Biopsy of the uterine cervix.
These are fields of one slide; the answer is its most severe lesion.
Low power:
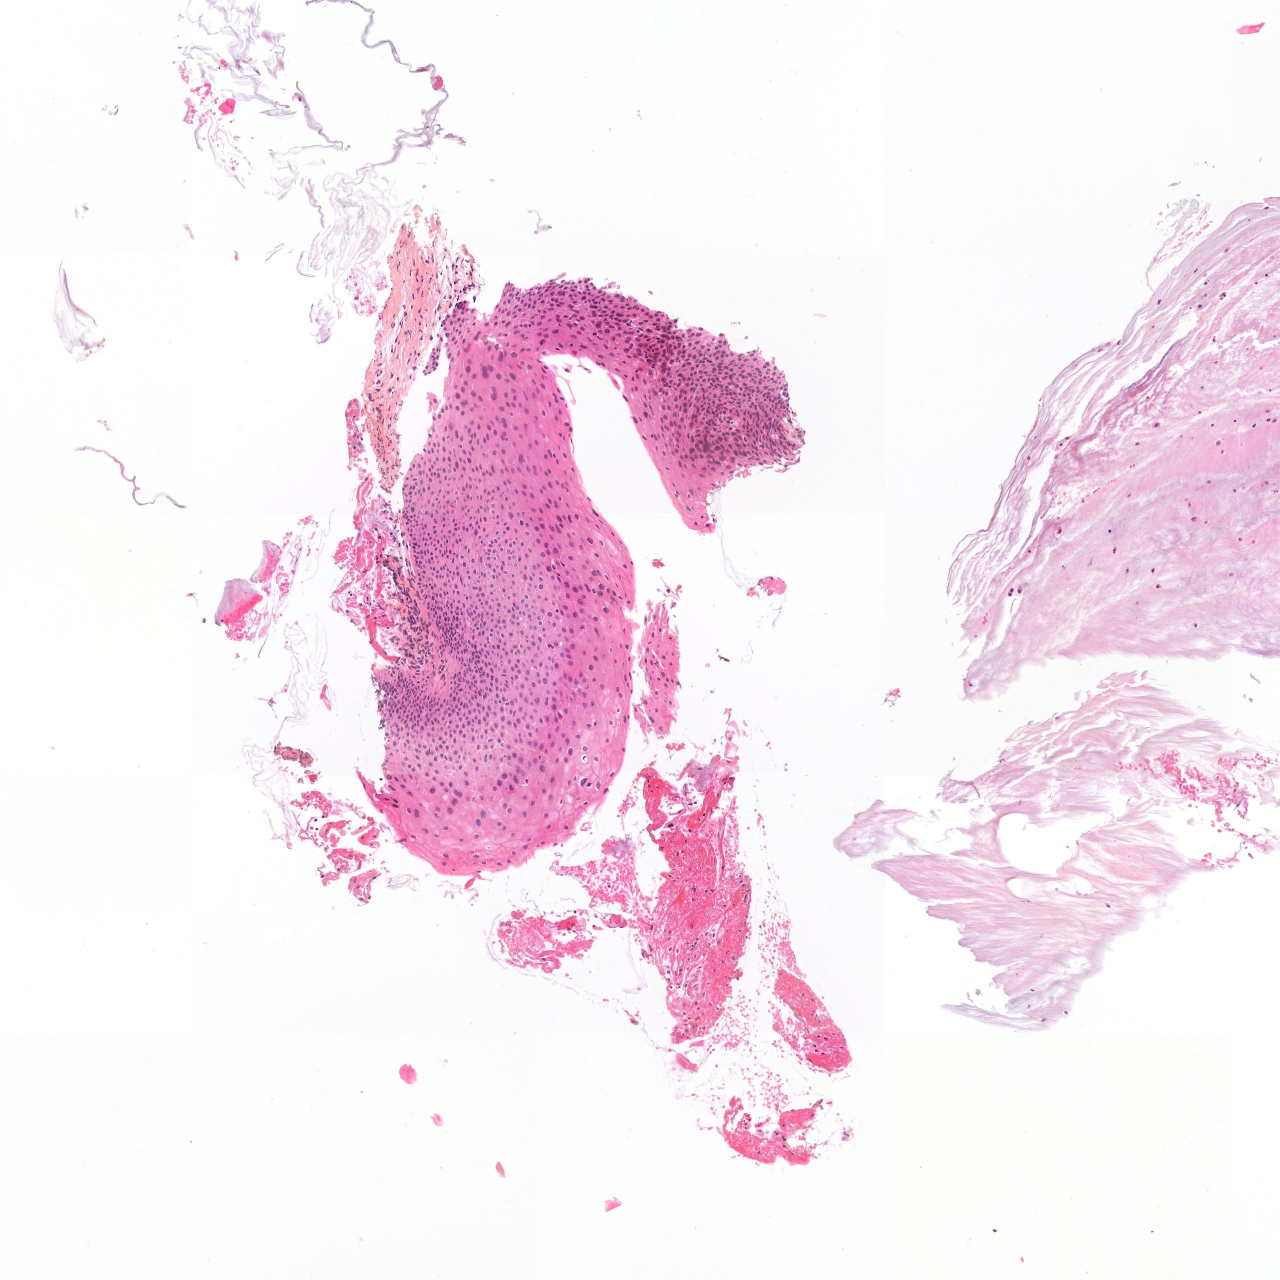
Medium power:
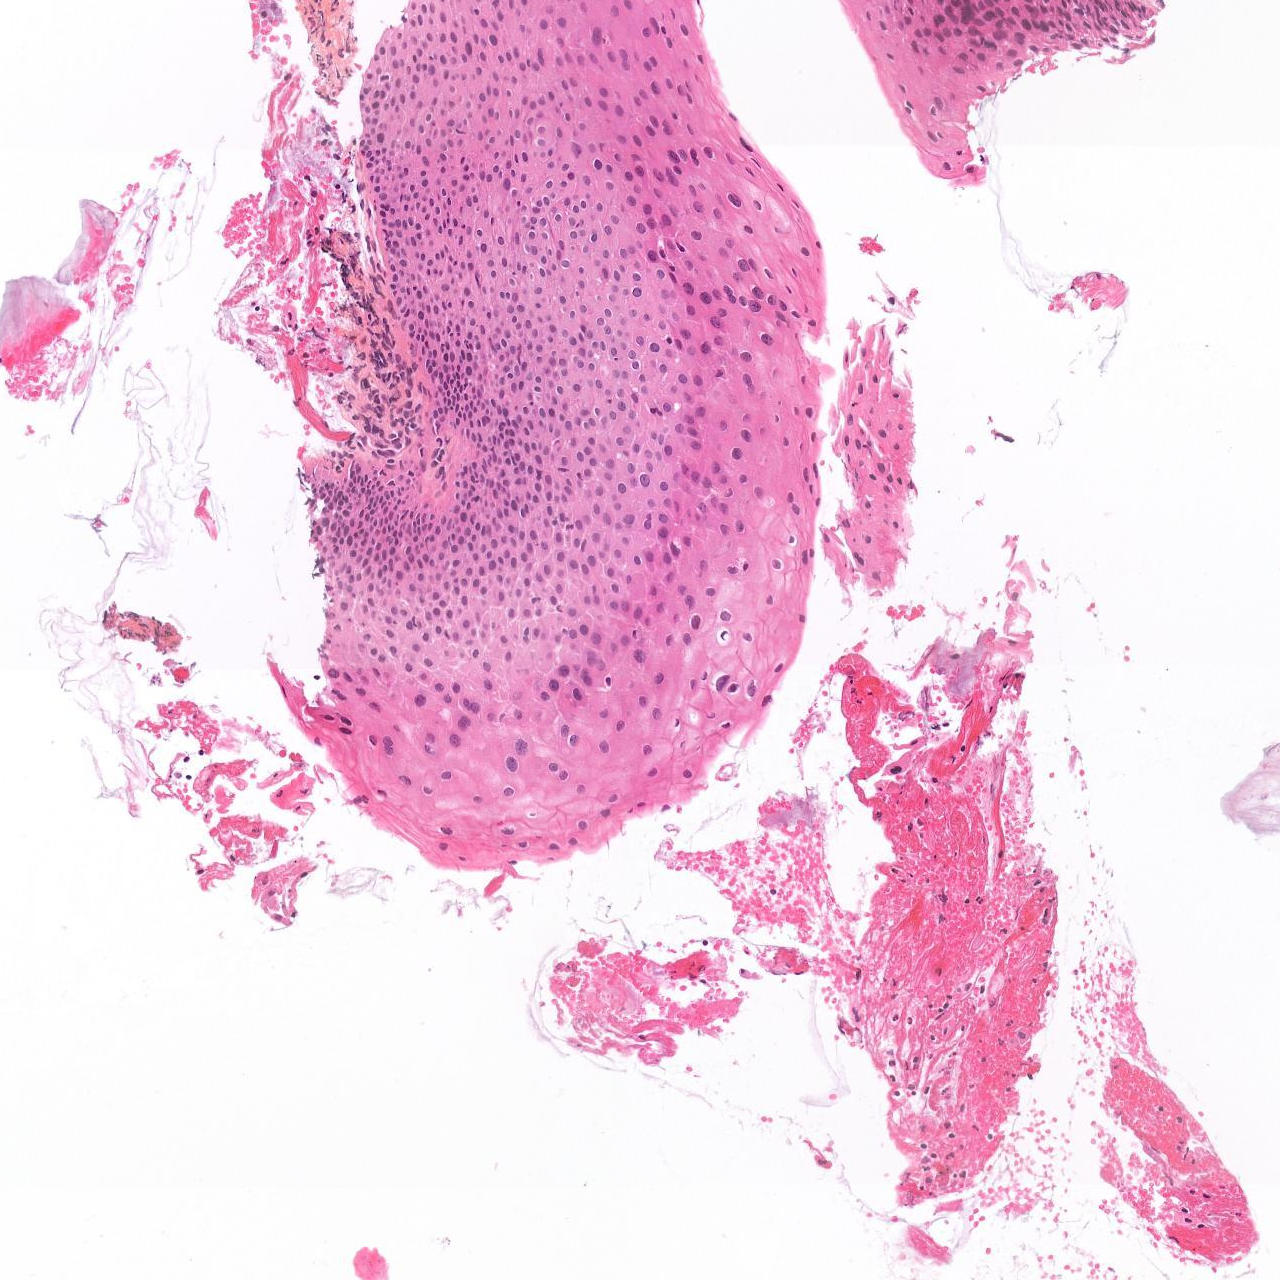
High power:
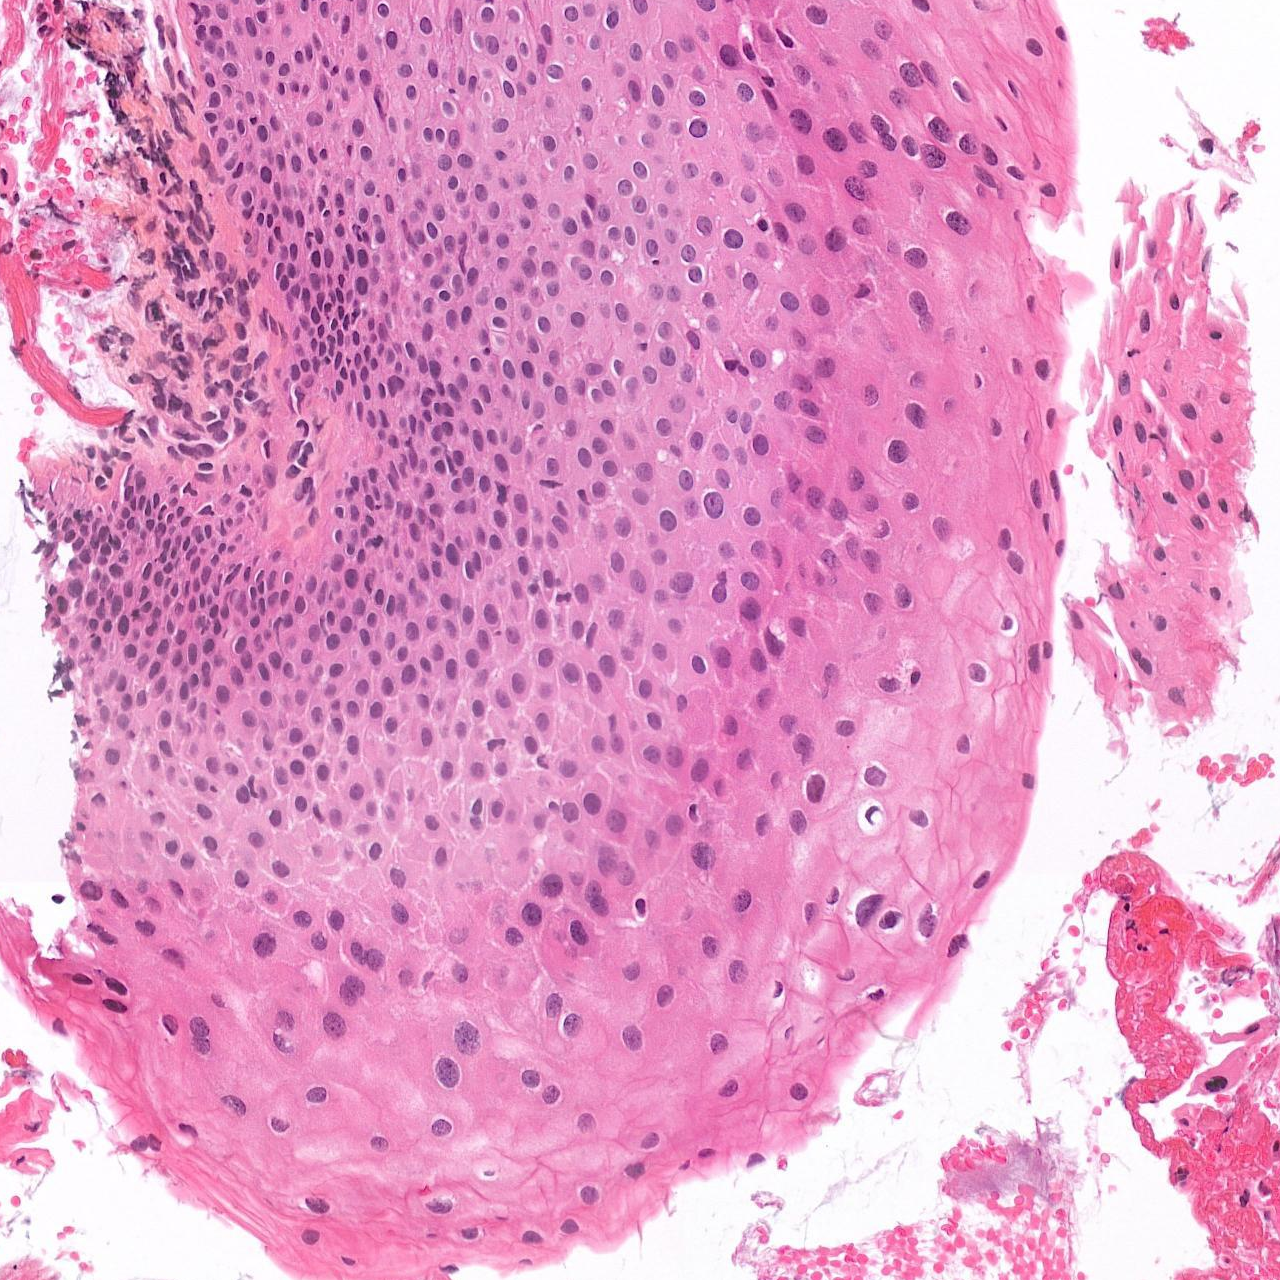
Most severe finding on the slide: LSIL (low-grade squamous intraepithelial lesion).